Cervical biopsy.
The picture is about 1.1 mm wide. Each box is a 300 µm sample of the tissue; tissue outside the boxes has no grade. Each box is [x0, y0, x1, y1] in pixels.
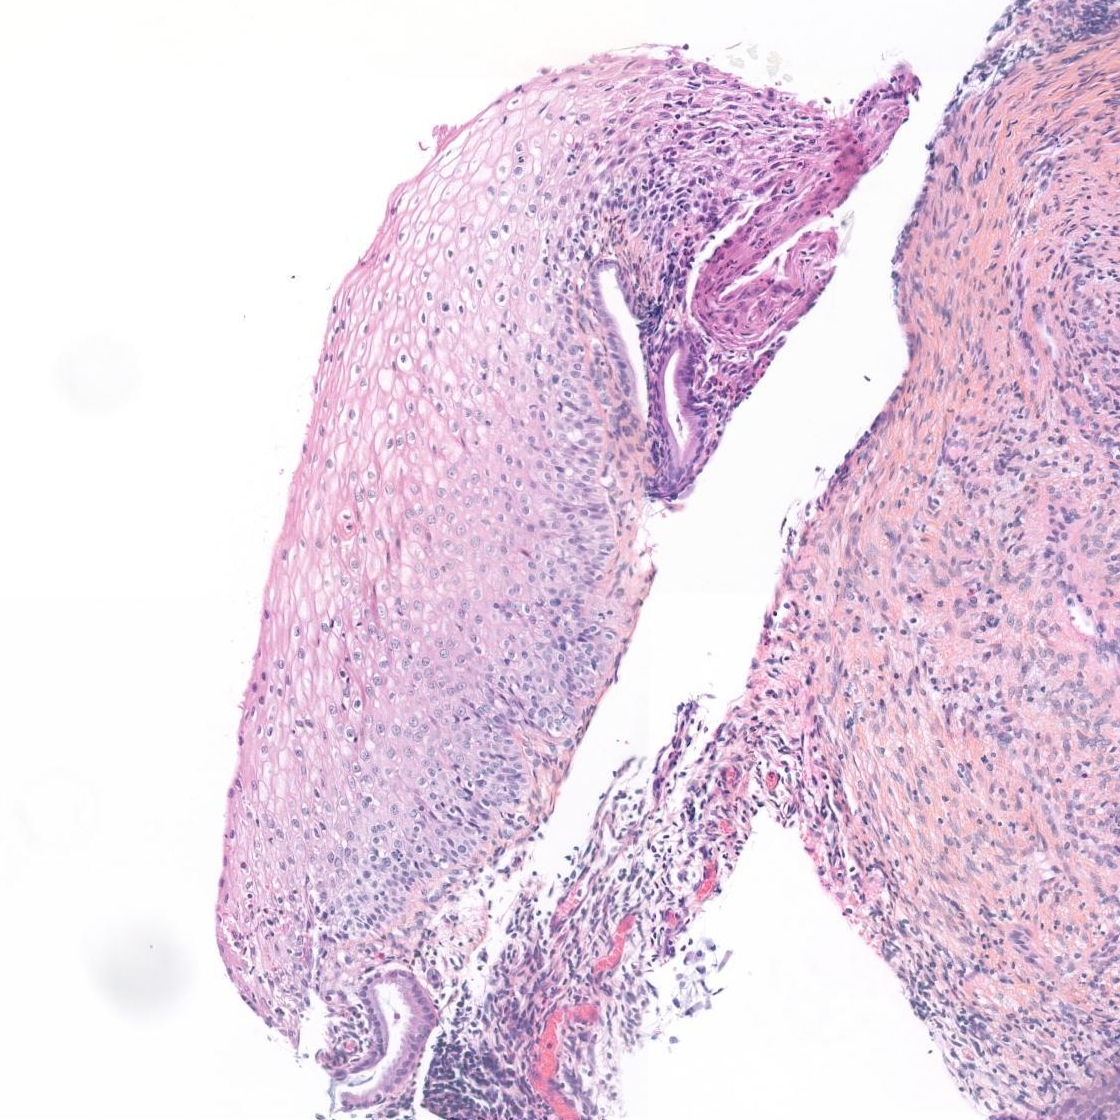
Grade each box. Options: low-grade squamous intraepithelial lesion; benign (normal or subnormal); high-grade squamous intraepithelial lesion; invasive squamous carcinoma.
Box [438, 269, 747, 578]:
Low-grade squamous intraepithelial lesion.
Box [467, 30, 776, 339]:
Low-grade squamous intraepithelial lesion.
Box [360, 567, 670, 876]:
Low-grade squamous intraepithelial lesion.
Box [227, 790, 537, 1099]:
Low-grade squamous intraepithelial lesion.